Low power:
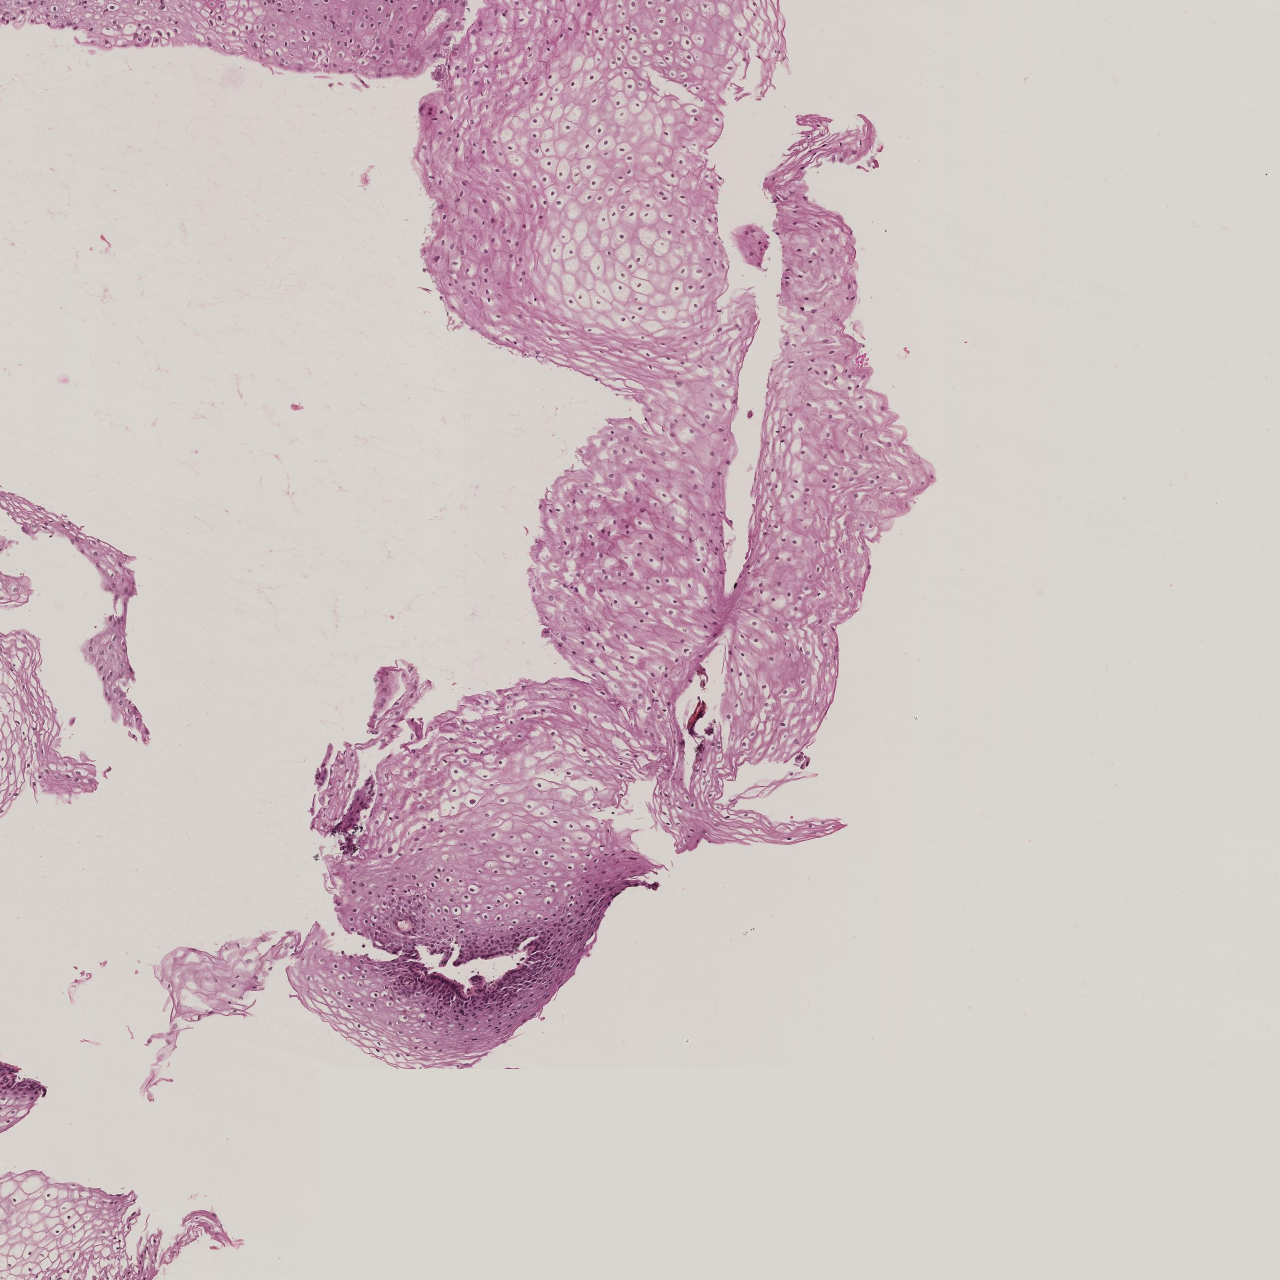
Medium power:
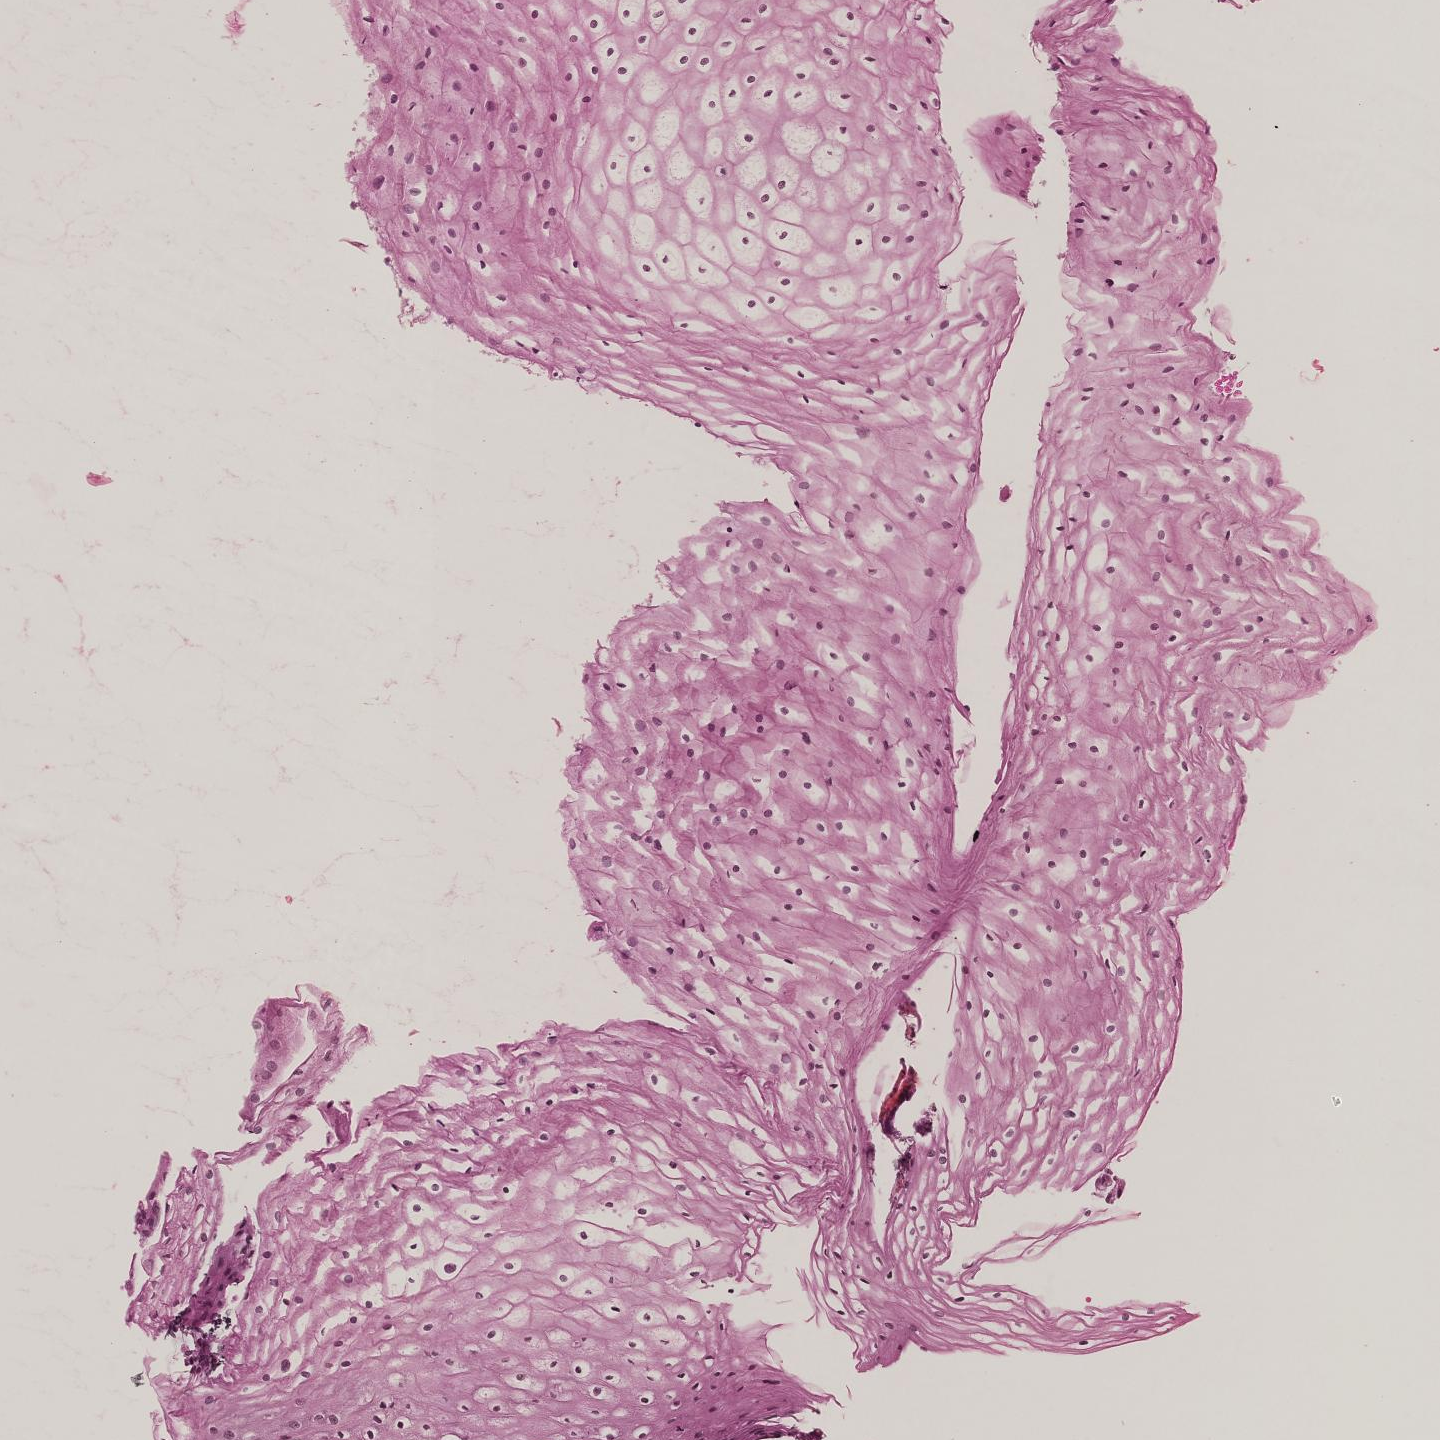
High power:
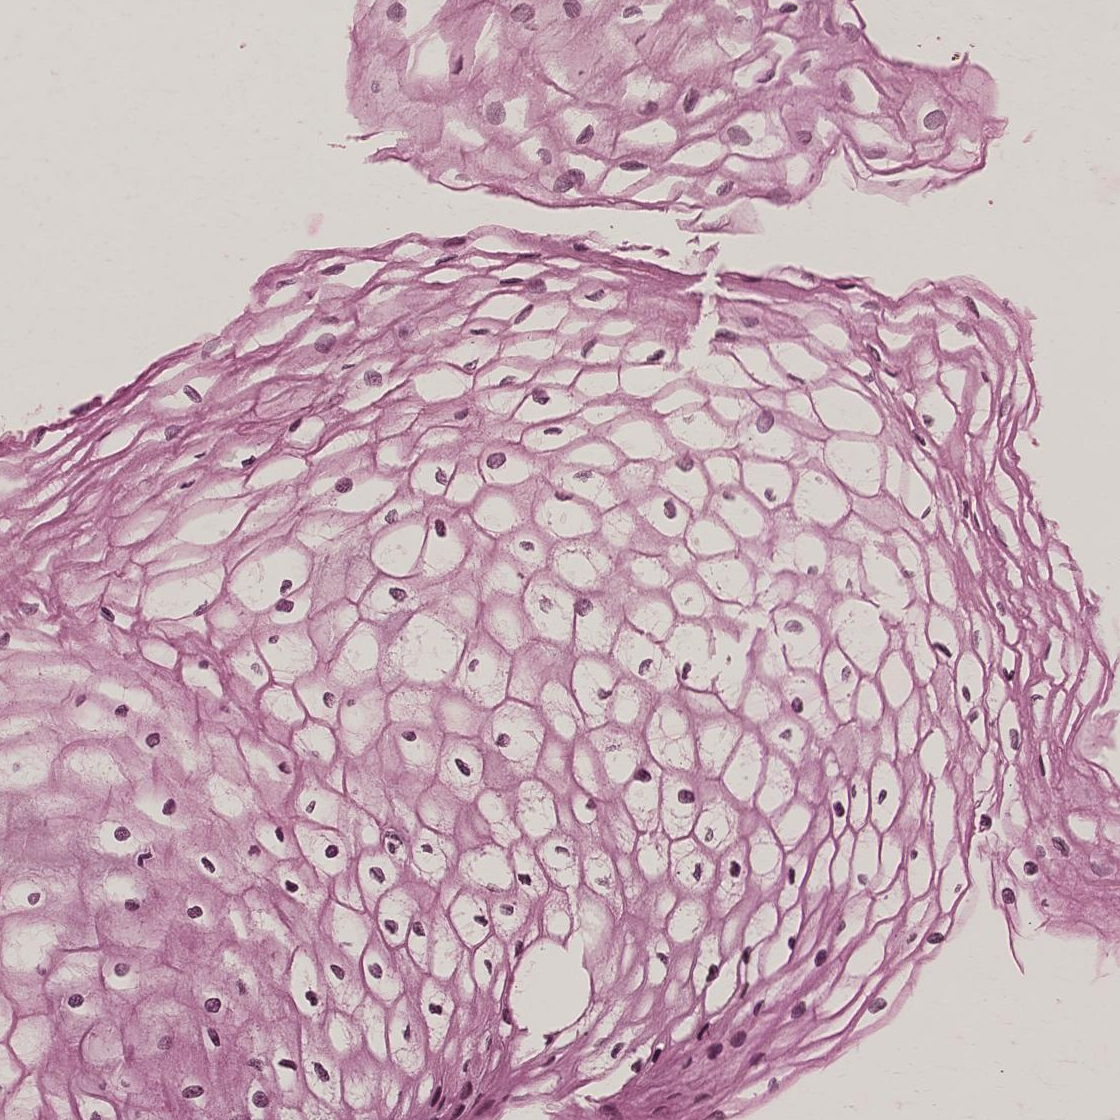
Biopsy of the uterine cervix.
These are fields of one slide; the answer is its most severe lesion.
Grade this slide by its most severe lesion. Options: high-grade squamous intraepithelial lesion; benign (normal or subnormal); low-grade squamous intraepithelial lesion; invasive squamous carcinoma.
Benign (normal or subnormal).